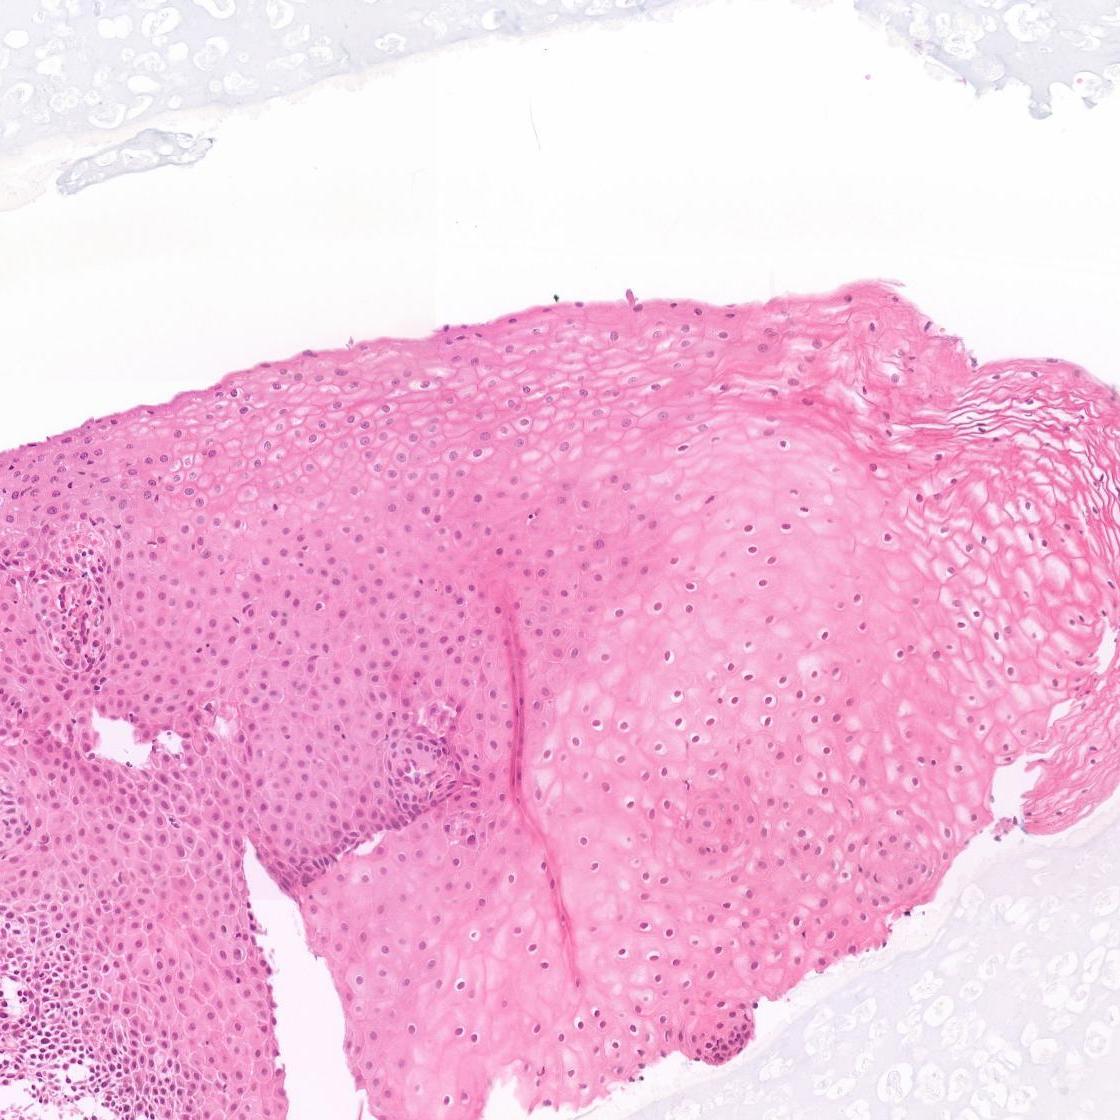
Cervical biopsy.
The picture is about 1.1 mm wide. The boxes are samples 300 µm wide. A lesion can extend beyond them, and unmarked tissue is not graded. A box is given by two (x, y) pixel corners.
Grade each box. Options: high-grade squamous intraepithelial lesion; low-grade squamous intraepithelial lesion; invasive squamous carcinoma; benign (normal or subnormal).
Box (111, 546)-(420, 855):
Benign (normal or subnormal).
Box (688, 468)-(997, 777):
Benign (normal or subnormal).